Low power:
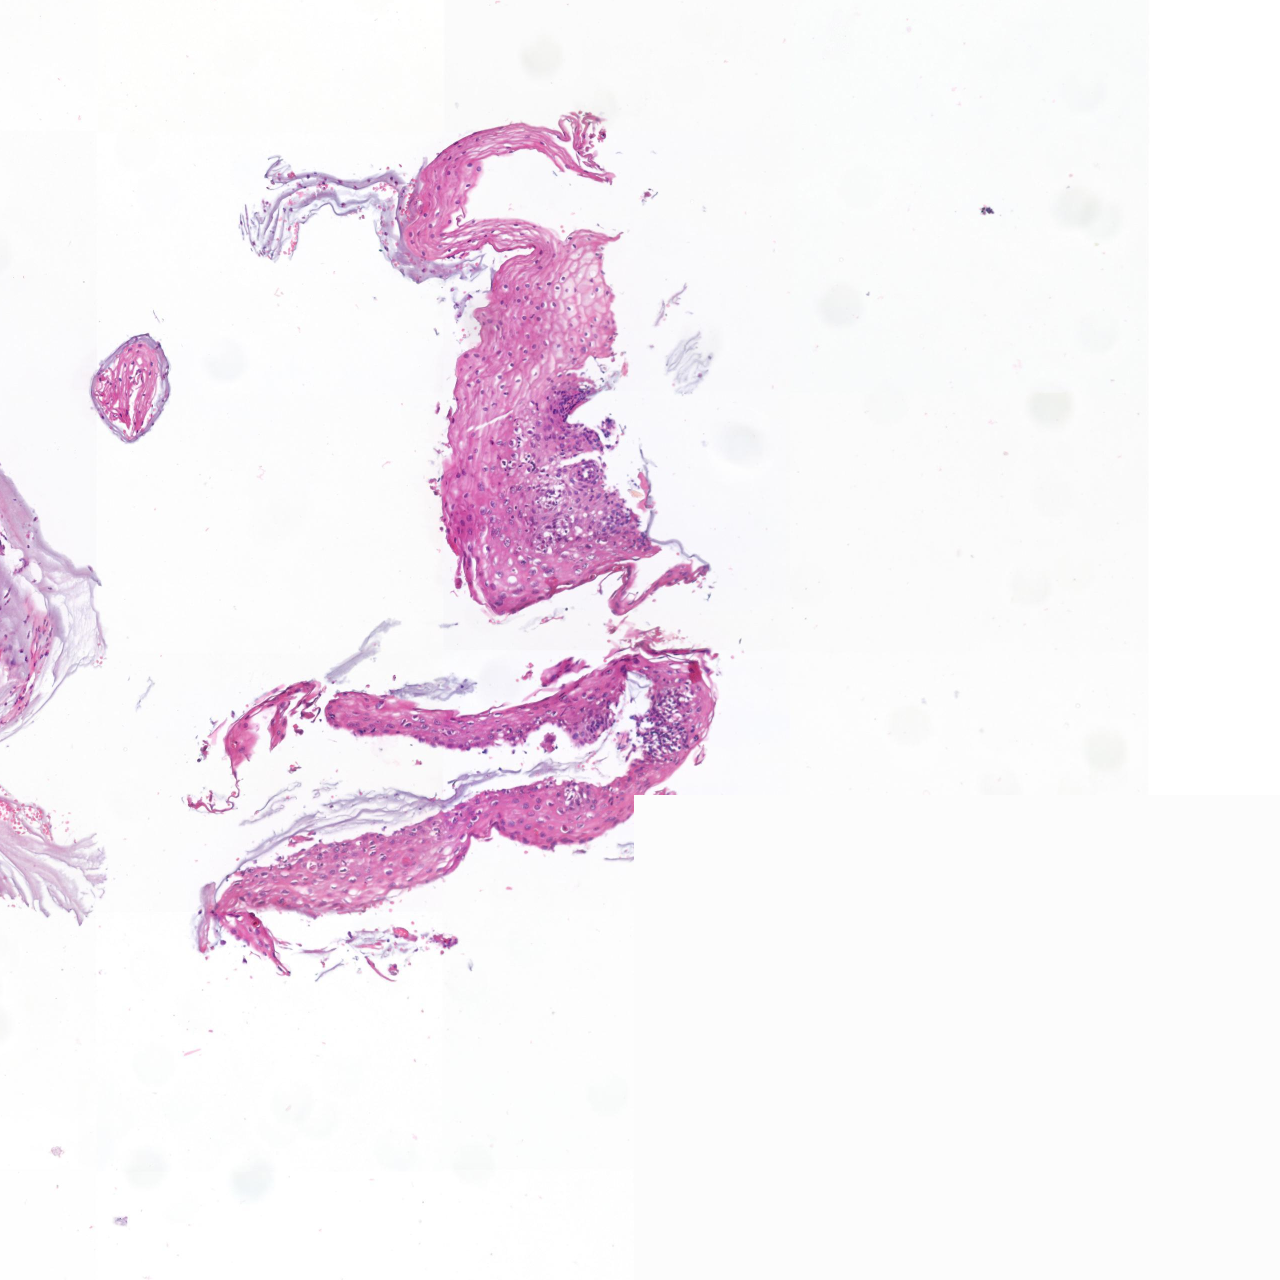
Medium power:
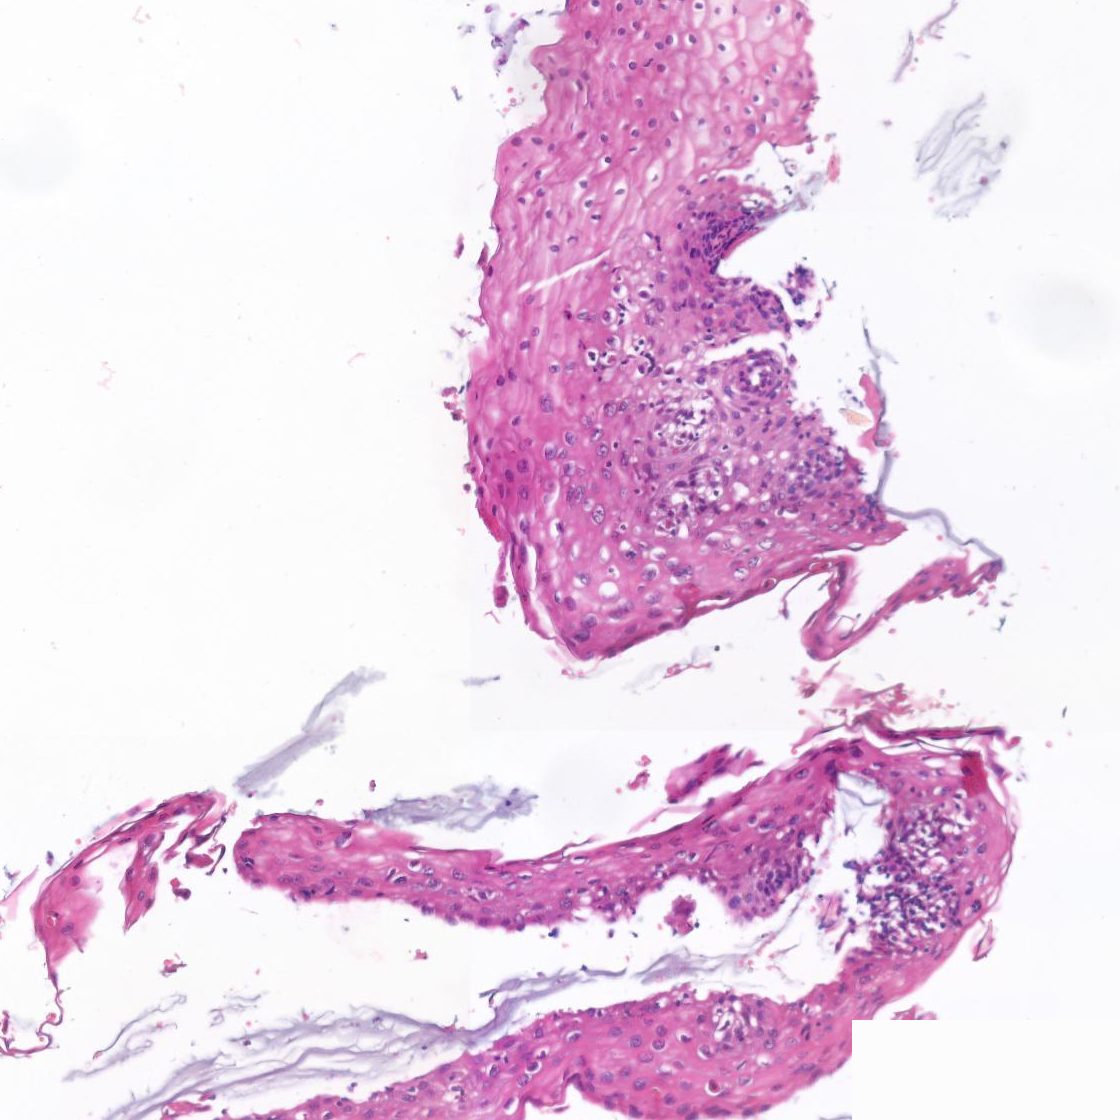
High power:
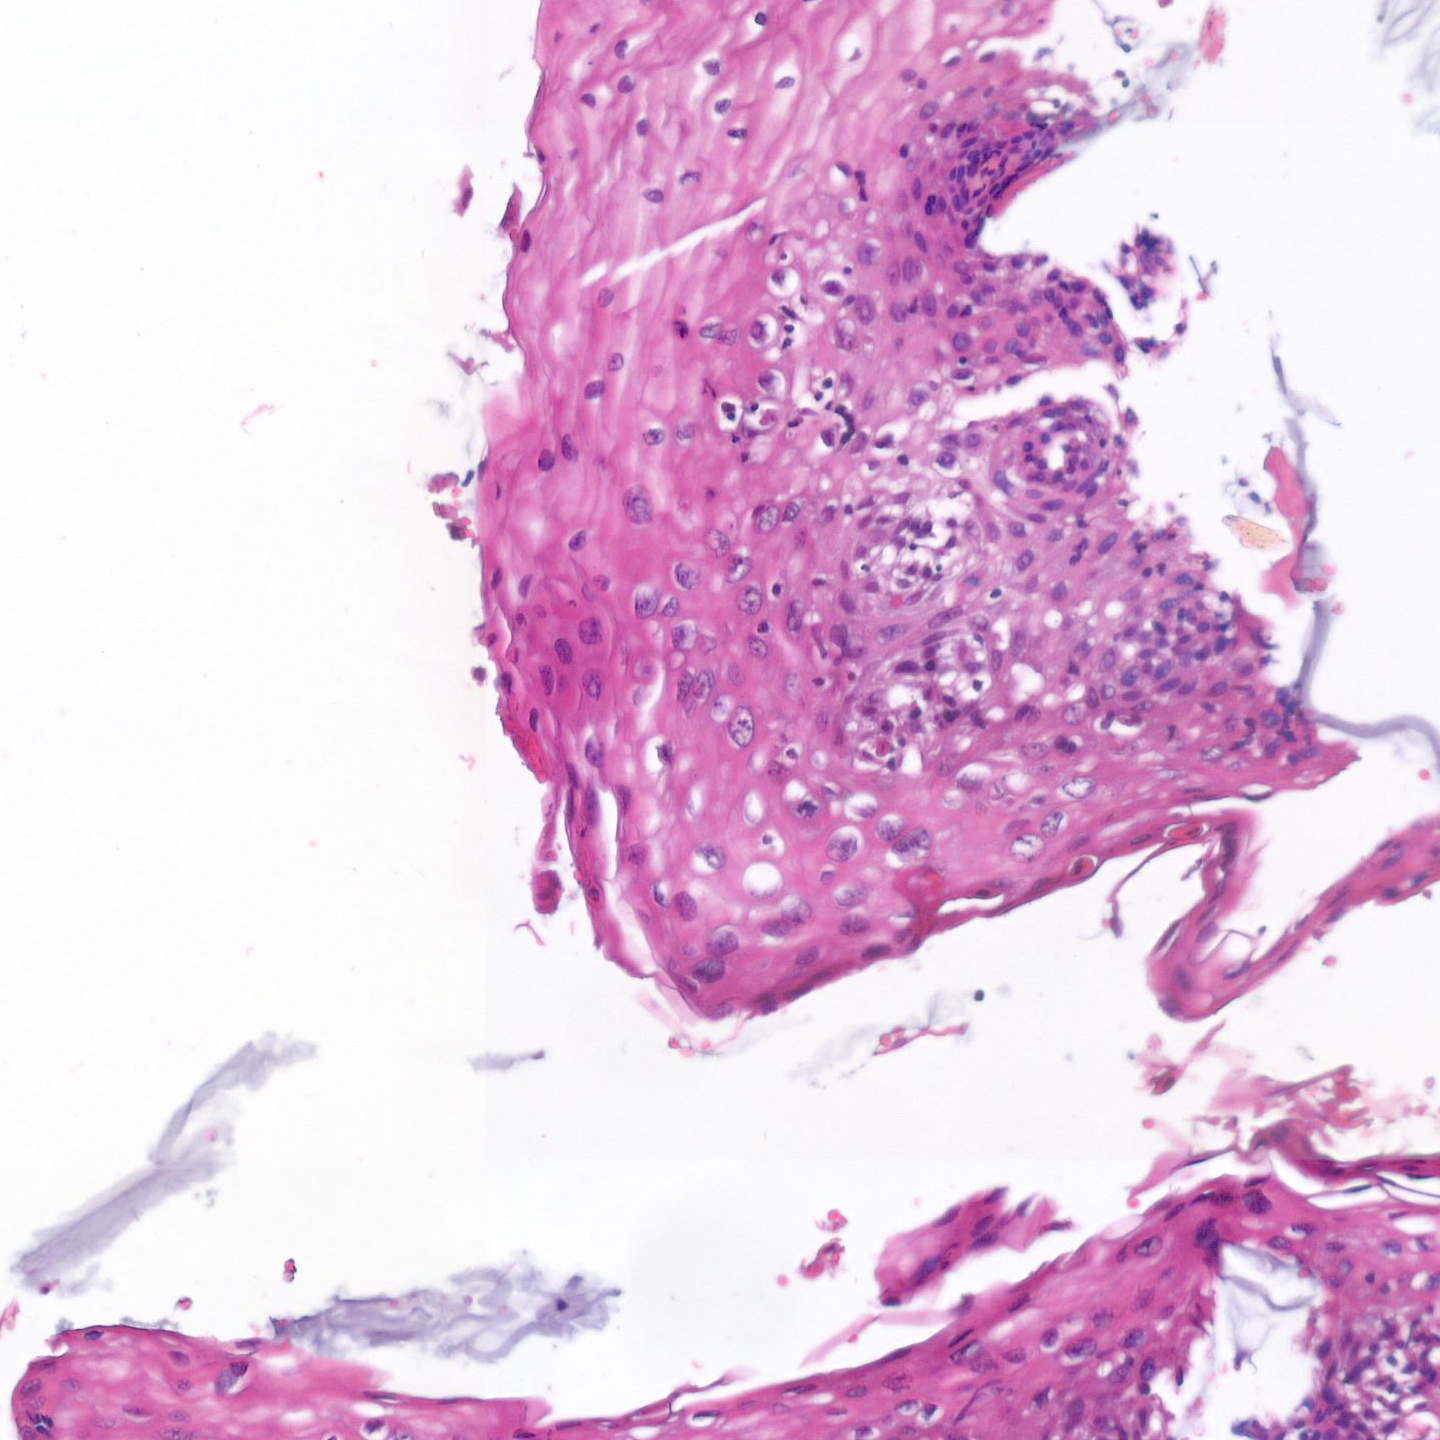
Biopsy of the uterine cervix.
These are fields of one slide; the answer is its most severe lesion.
Most severe finding on the slide: low-grade squamous intraepithelial lesion.